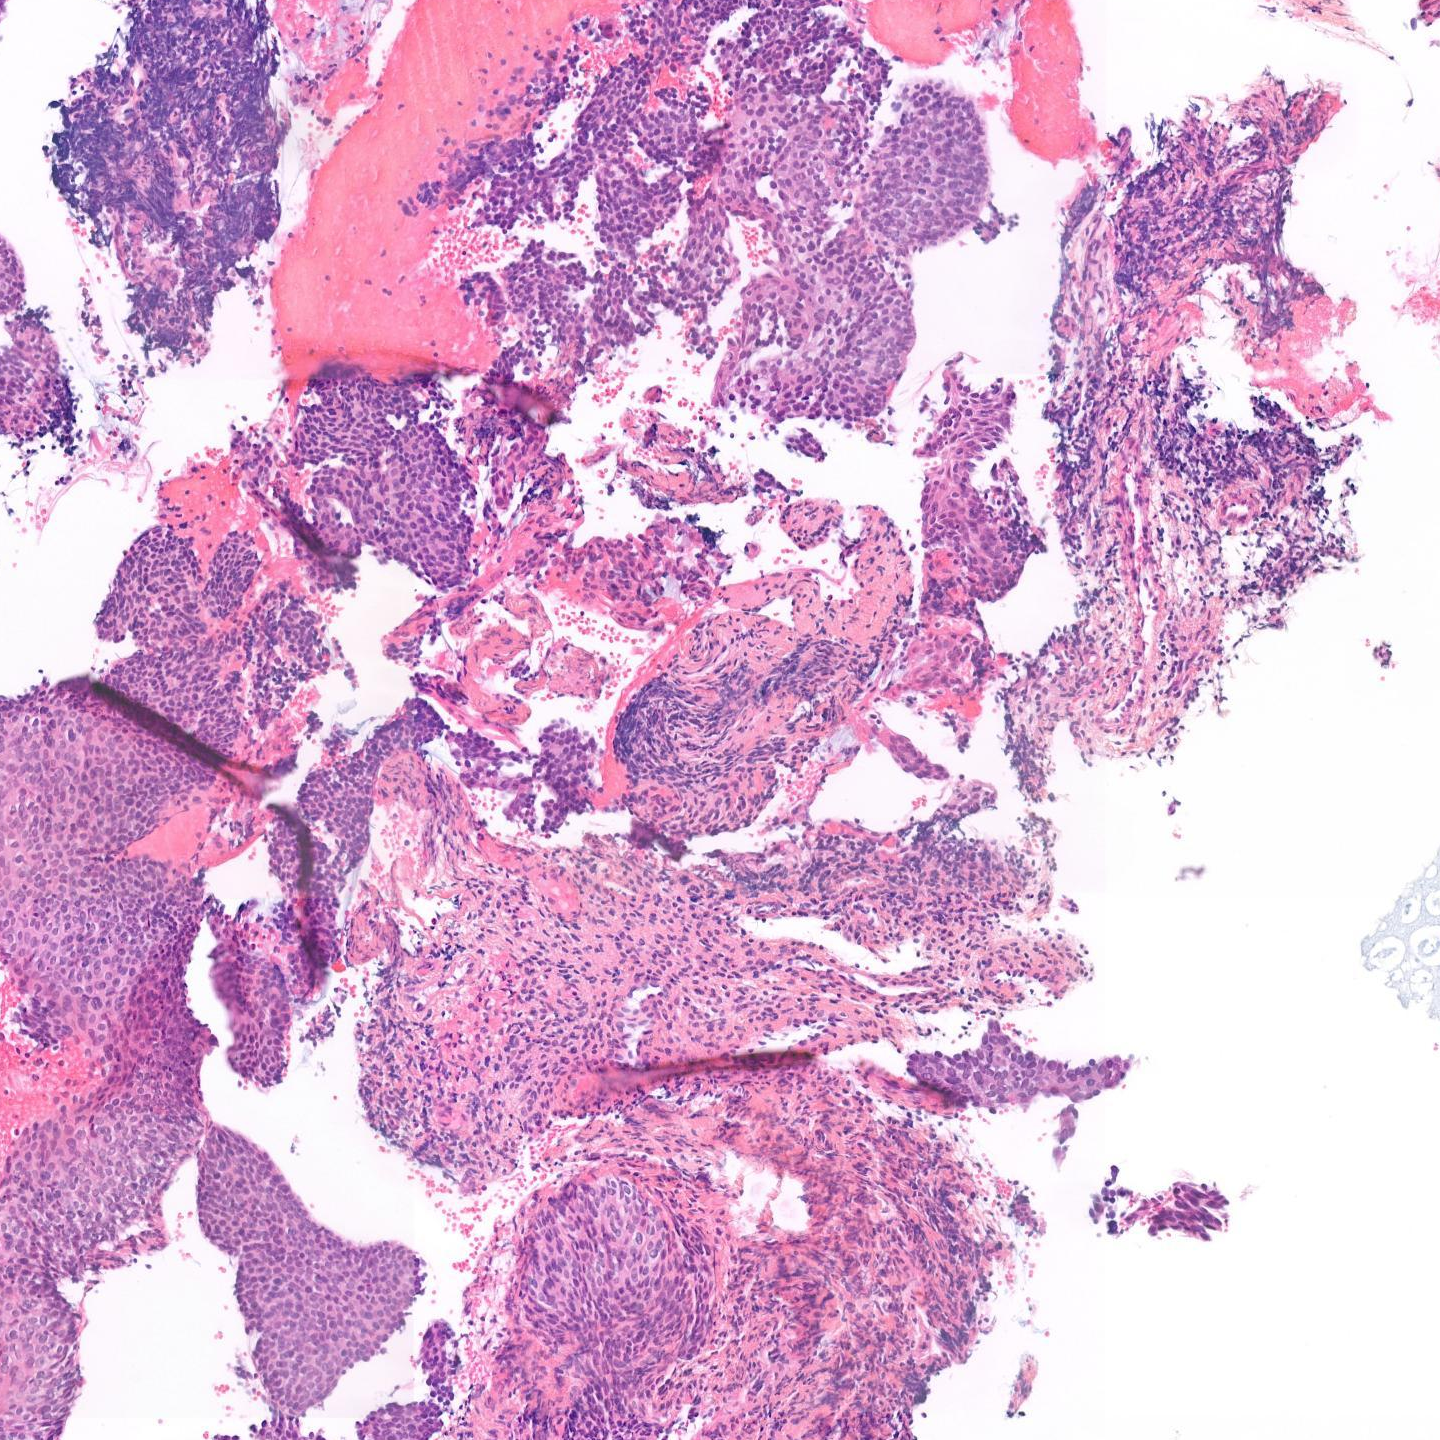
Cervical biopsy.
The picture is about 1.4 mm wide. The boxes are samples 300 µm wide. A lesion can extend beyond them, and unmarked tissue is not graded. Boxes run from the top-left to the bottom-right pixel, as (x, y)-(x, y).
Invasive cancer (squamous carcinoma): (349, 321)-(658, 631); (532, 1064)-(841, 1373)